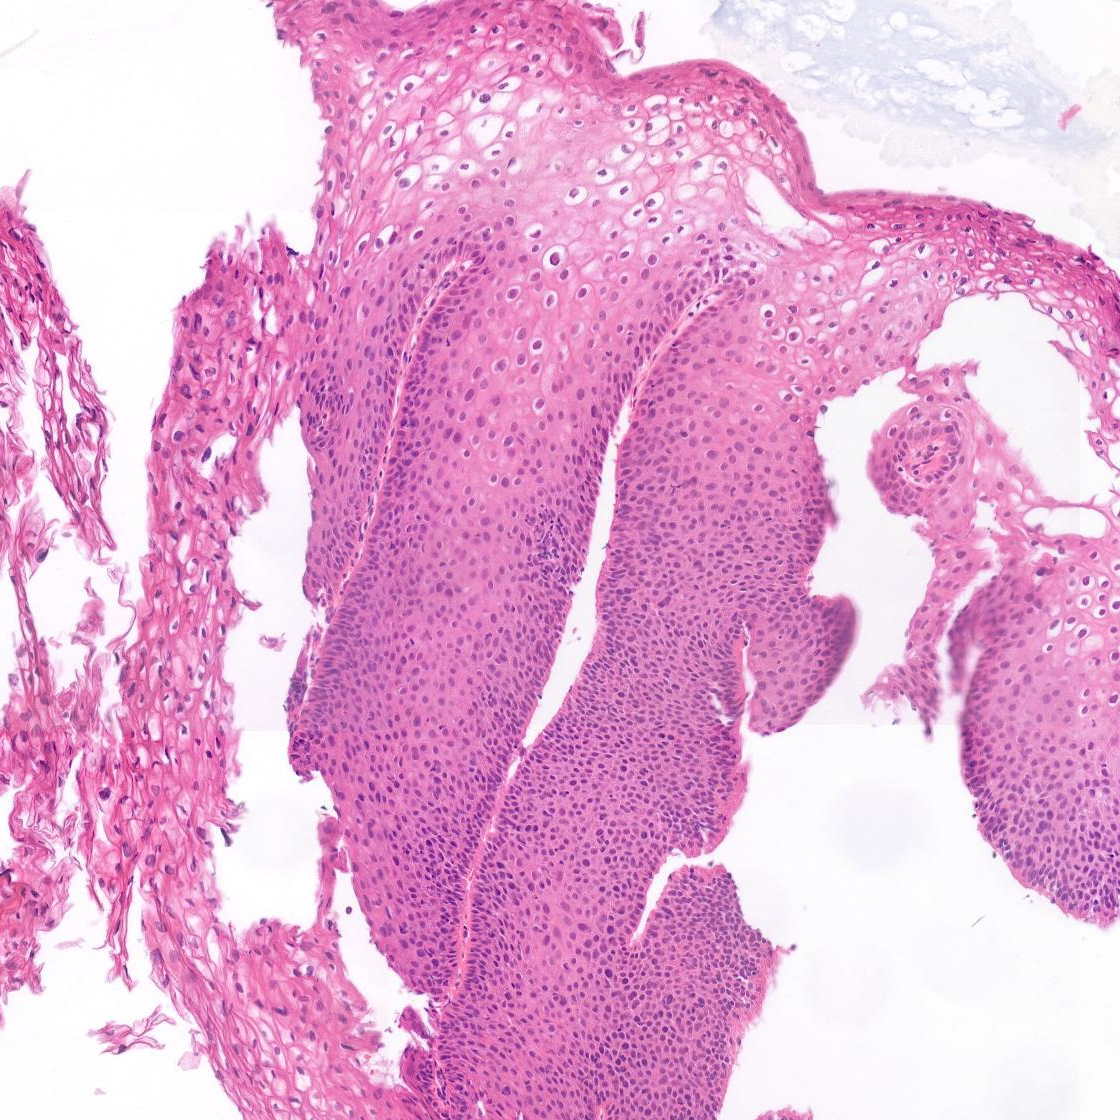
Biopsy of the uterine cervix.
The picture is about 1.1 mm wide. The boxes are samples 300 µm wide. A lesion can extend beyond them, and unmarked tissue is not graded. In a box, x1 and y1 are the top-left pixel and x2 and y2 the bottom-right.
LSIL (low-grade squamous intraepithelial lesion): x1=437 y1=67 x2=746 y2=376; x1=351 y1=635 x2=661 y2=945